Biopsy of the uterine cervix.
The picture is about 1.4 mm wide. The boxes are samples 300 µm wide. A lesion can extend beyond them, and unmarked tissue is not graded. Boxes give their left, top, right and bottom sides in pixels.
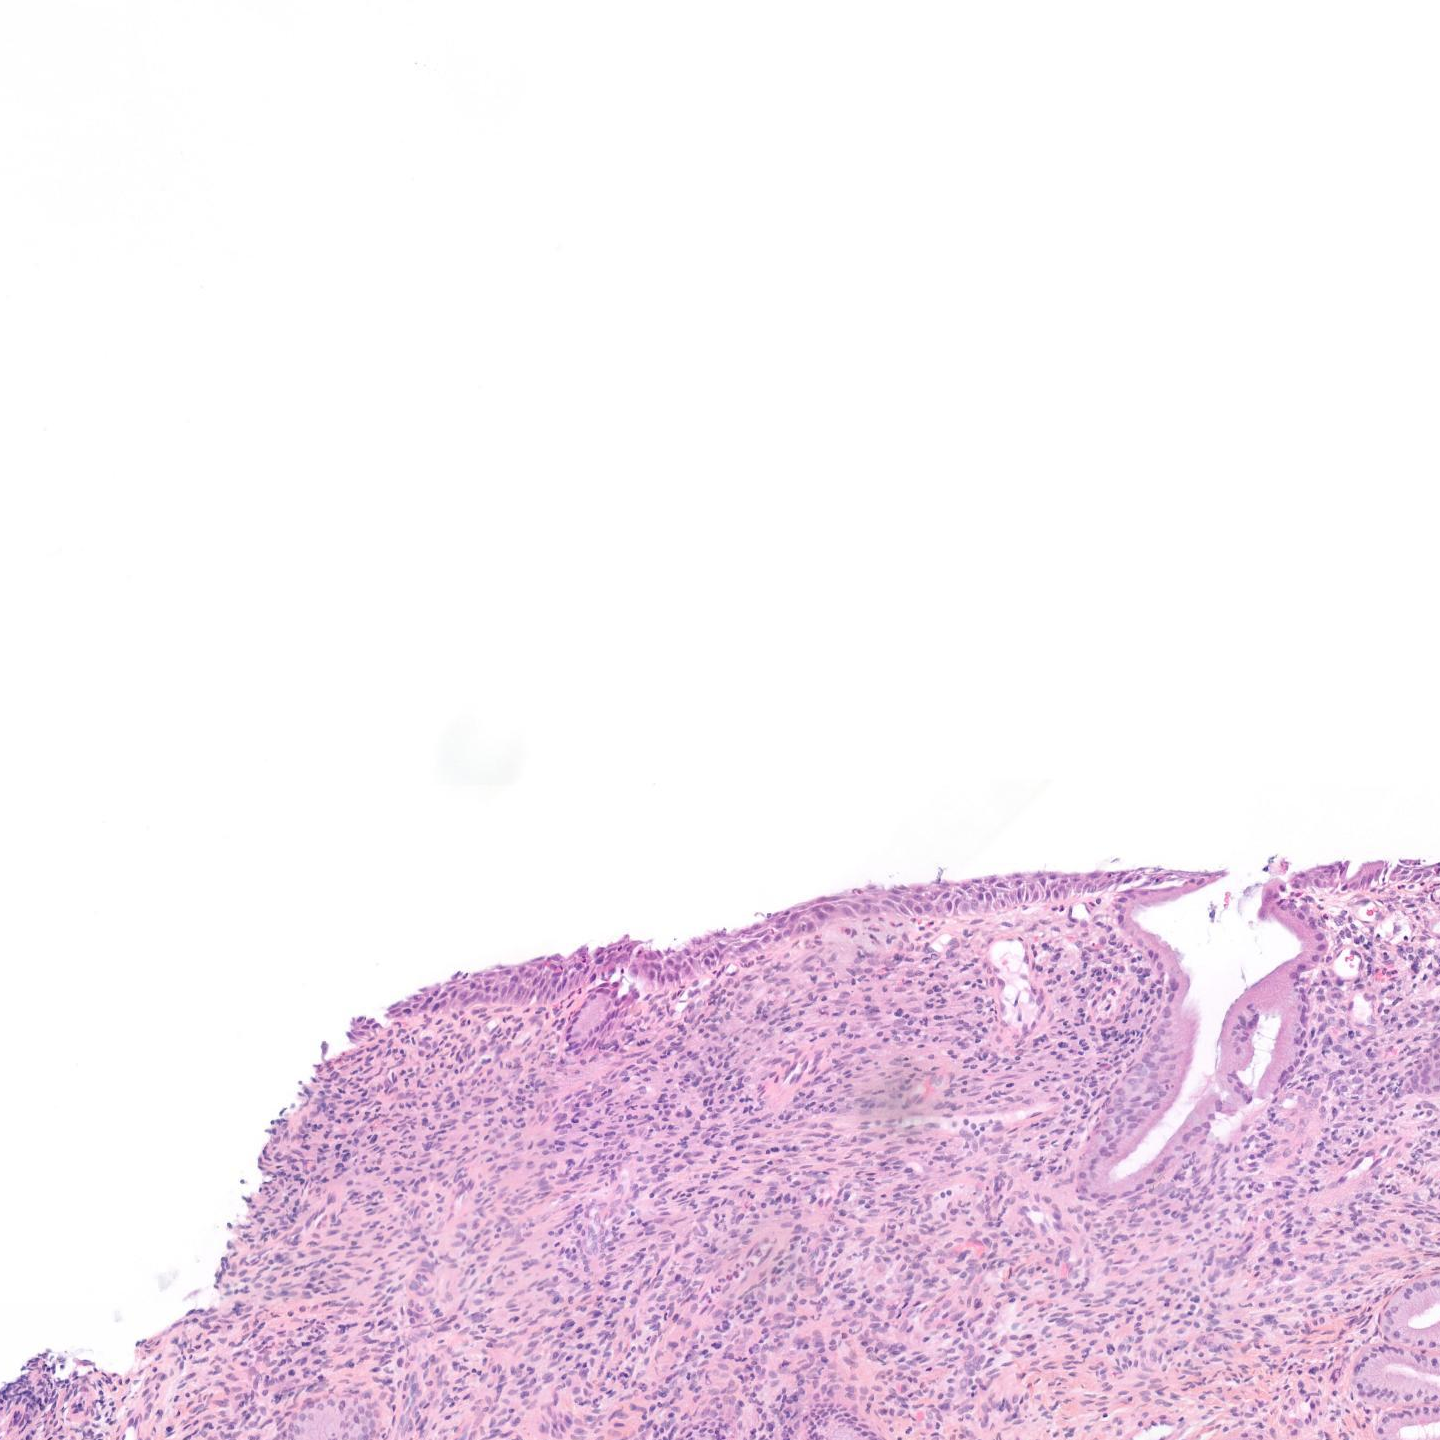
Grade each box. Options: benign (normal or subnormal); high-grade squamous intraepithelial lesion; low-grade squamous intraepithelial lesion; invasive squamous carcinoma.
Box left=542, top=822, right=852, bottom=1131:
Benign (normal or subnormal).
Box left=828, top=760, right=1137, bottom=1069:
Benign (normal or subnormal).